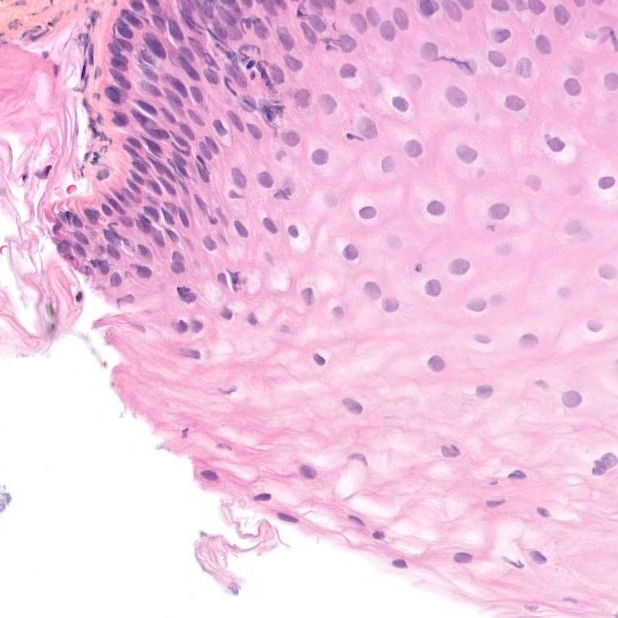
Biopsy of the uterine cervix.
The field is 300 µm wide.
Benign.